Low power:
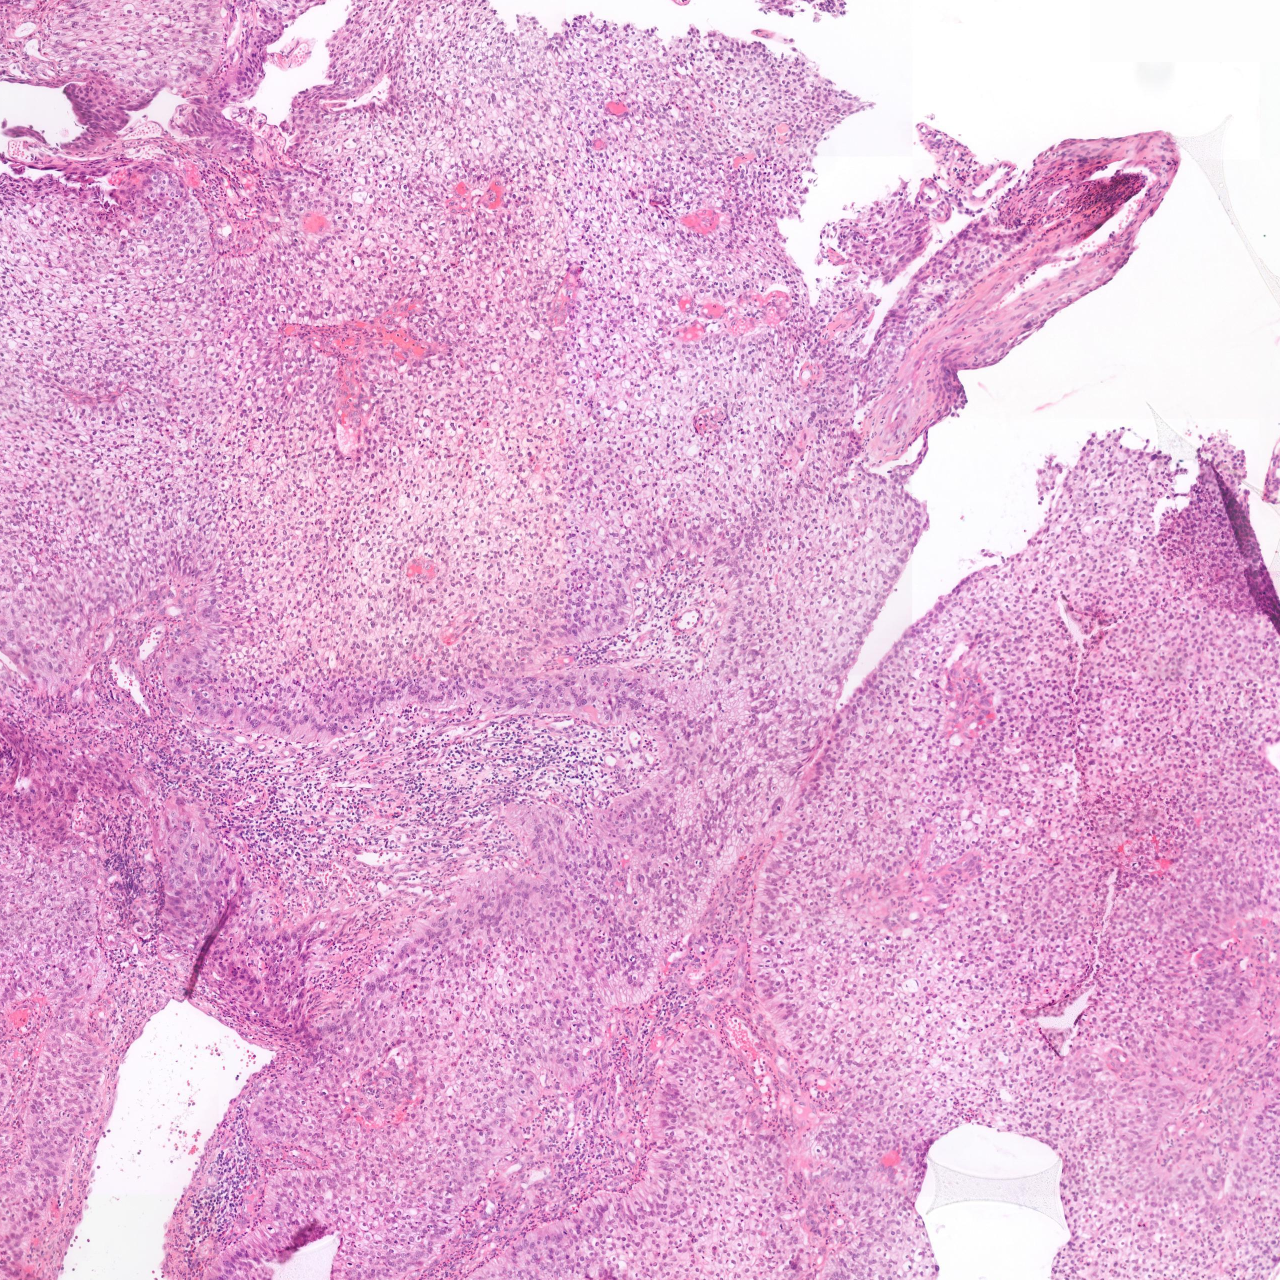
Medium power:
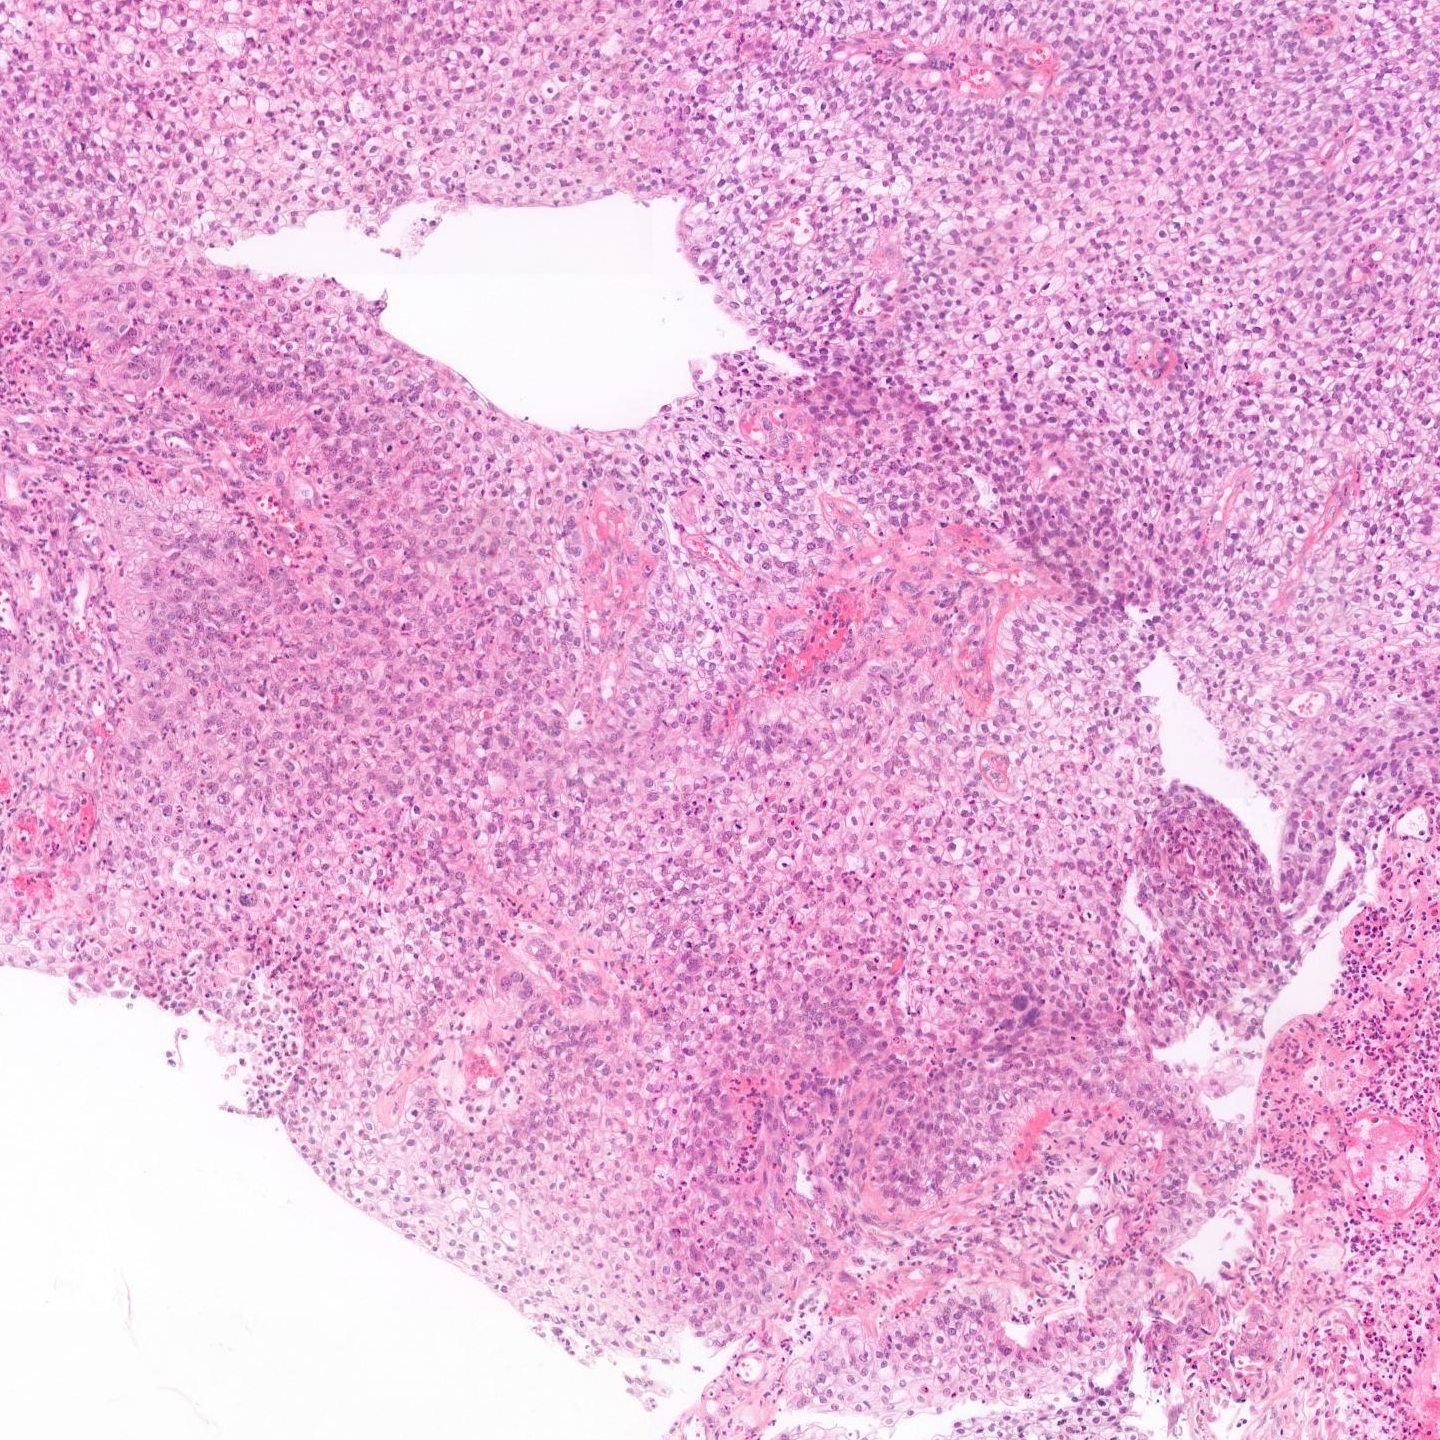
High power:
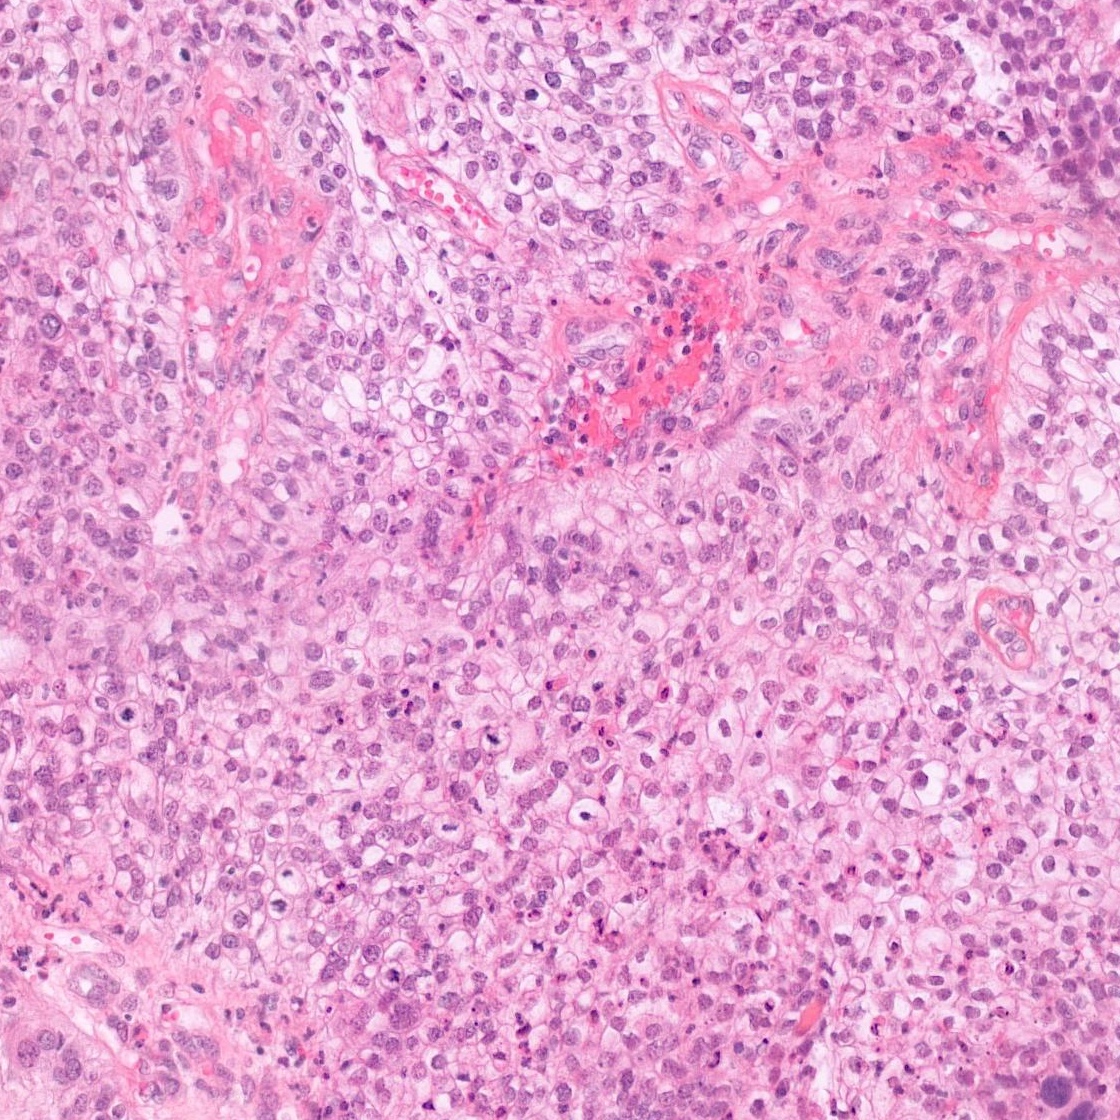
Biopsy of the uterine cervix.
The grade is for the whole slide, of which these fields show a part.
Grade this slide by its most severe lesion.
Slide grade: invasive squamous carcinoma.